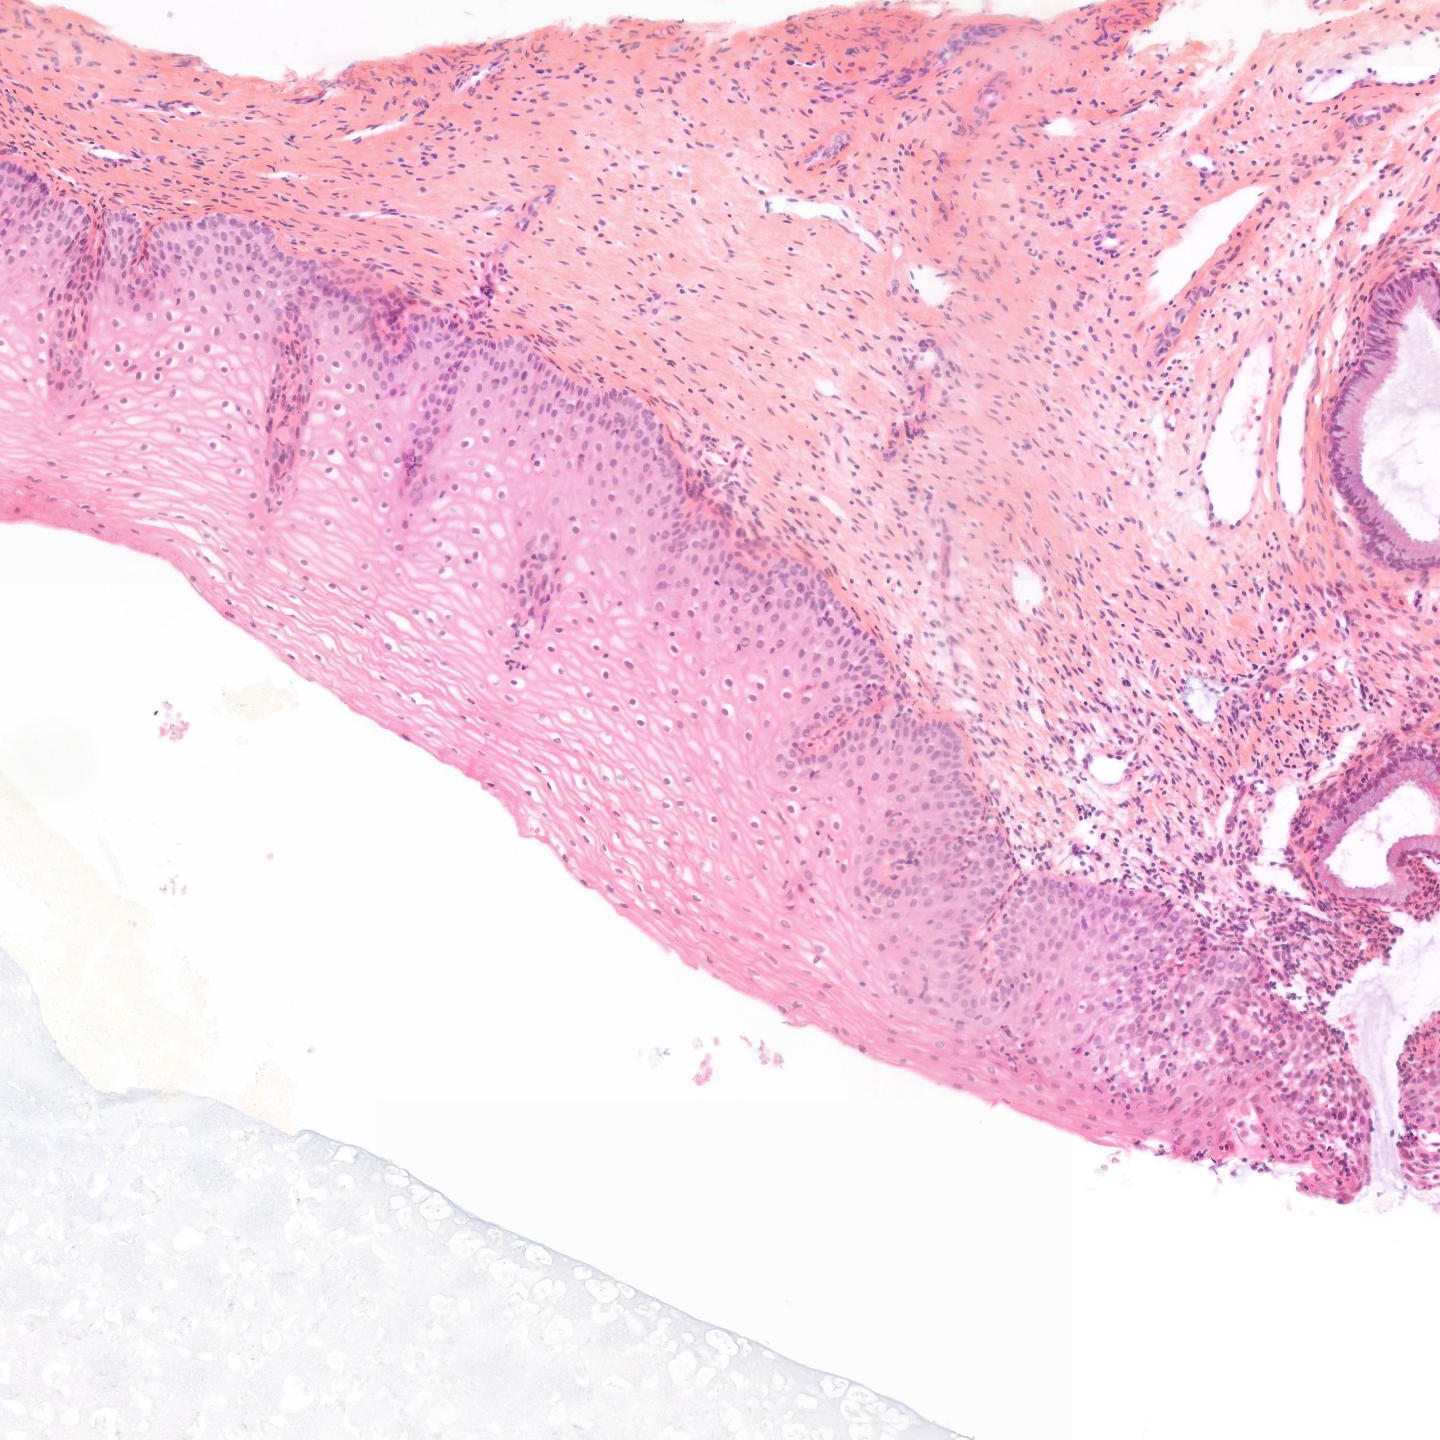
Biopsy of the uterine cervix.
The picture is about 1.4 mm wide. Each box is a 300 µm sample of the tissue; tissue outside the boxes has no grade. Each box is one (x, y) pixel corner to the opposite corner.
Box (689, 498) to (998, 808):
Benign (normal or subnormal).